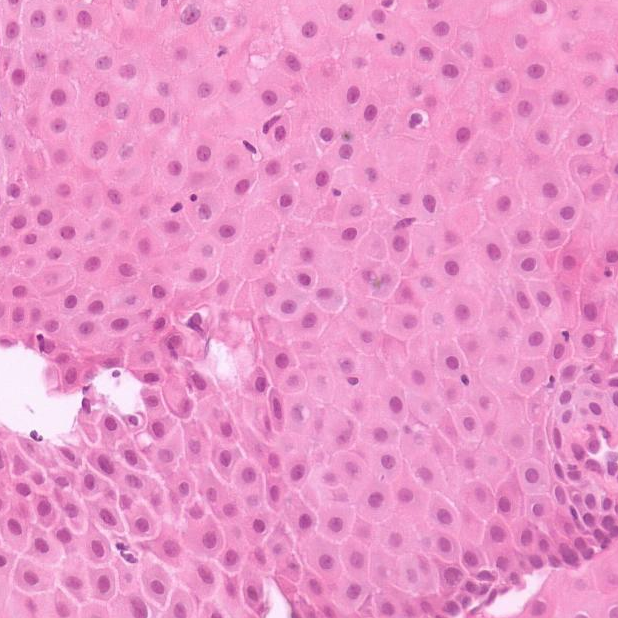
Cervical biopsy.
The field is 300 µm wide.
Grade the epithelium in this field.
Benign.